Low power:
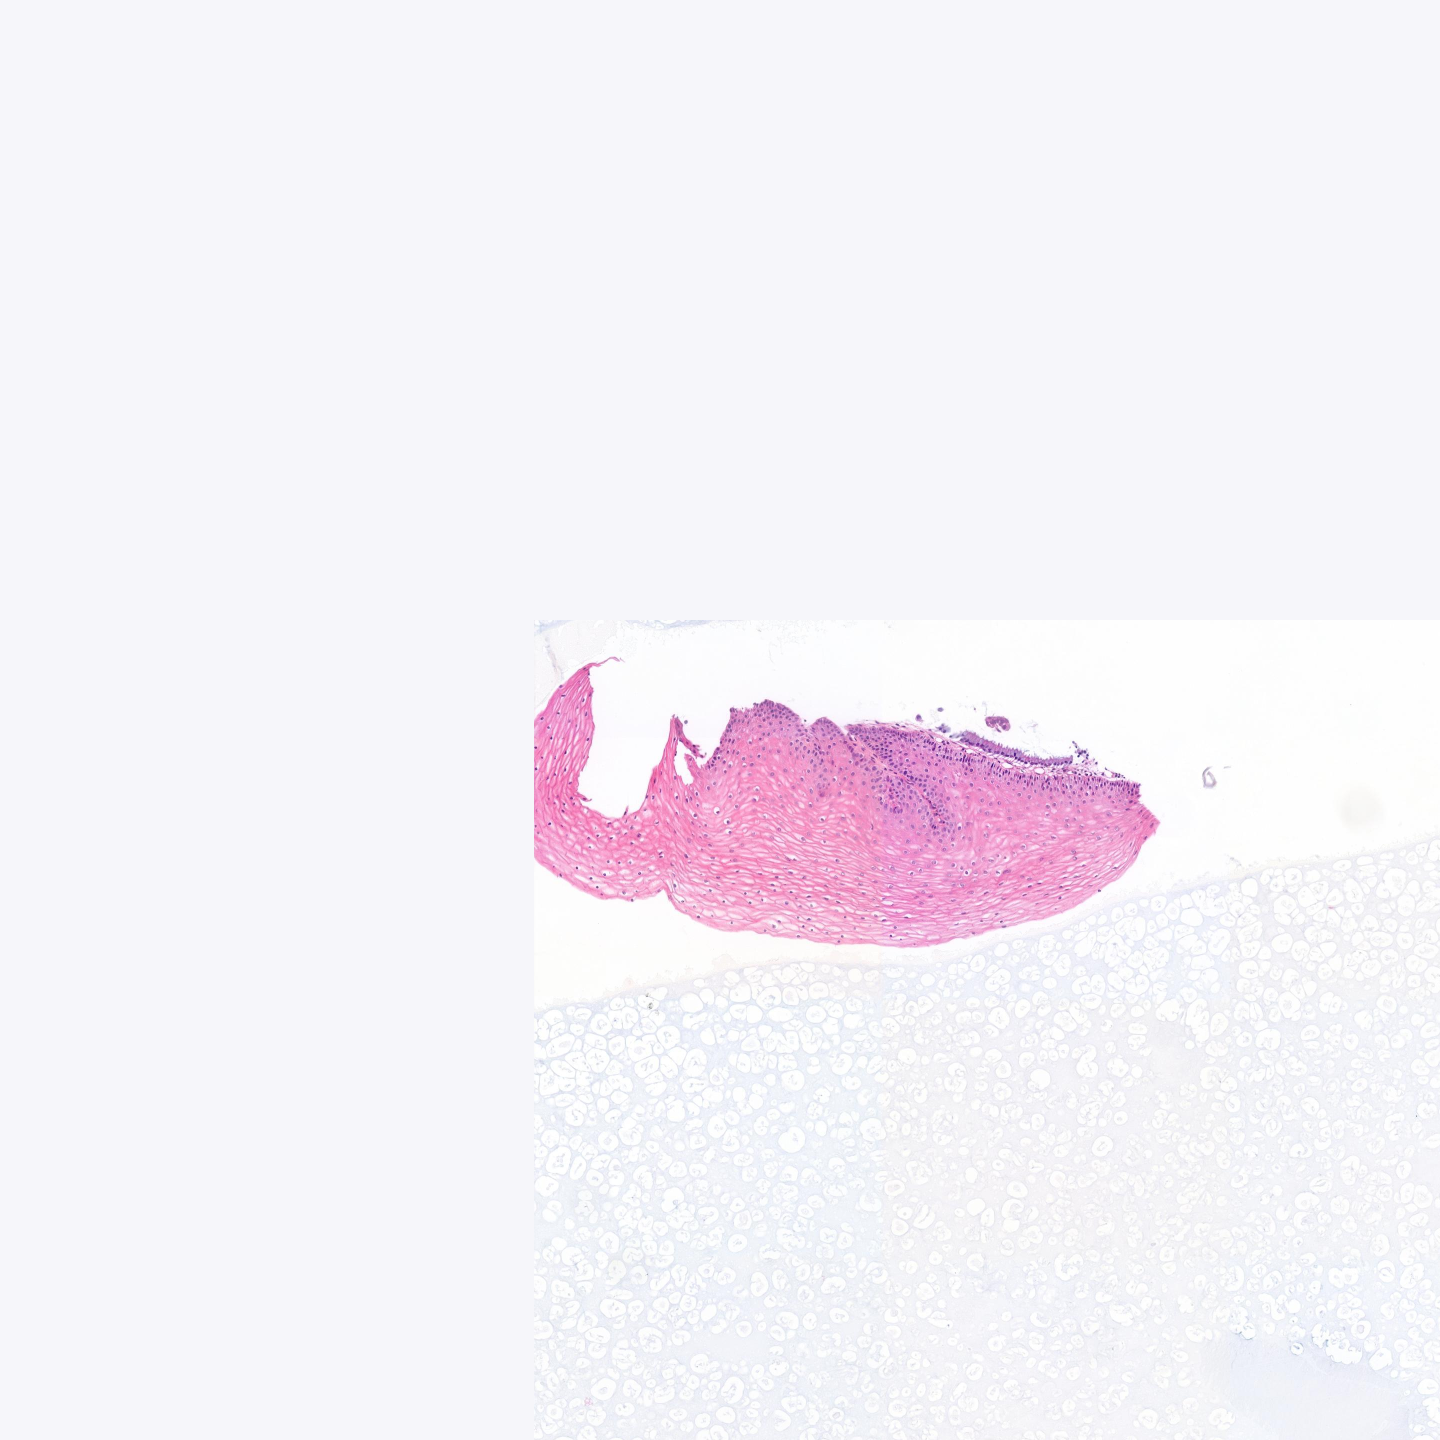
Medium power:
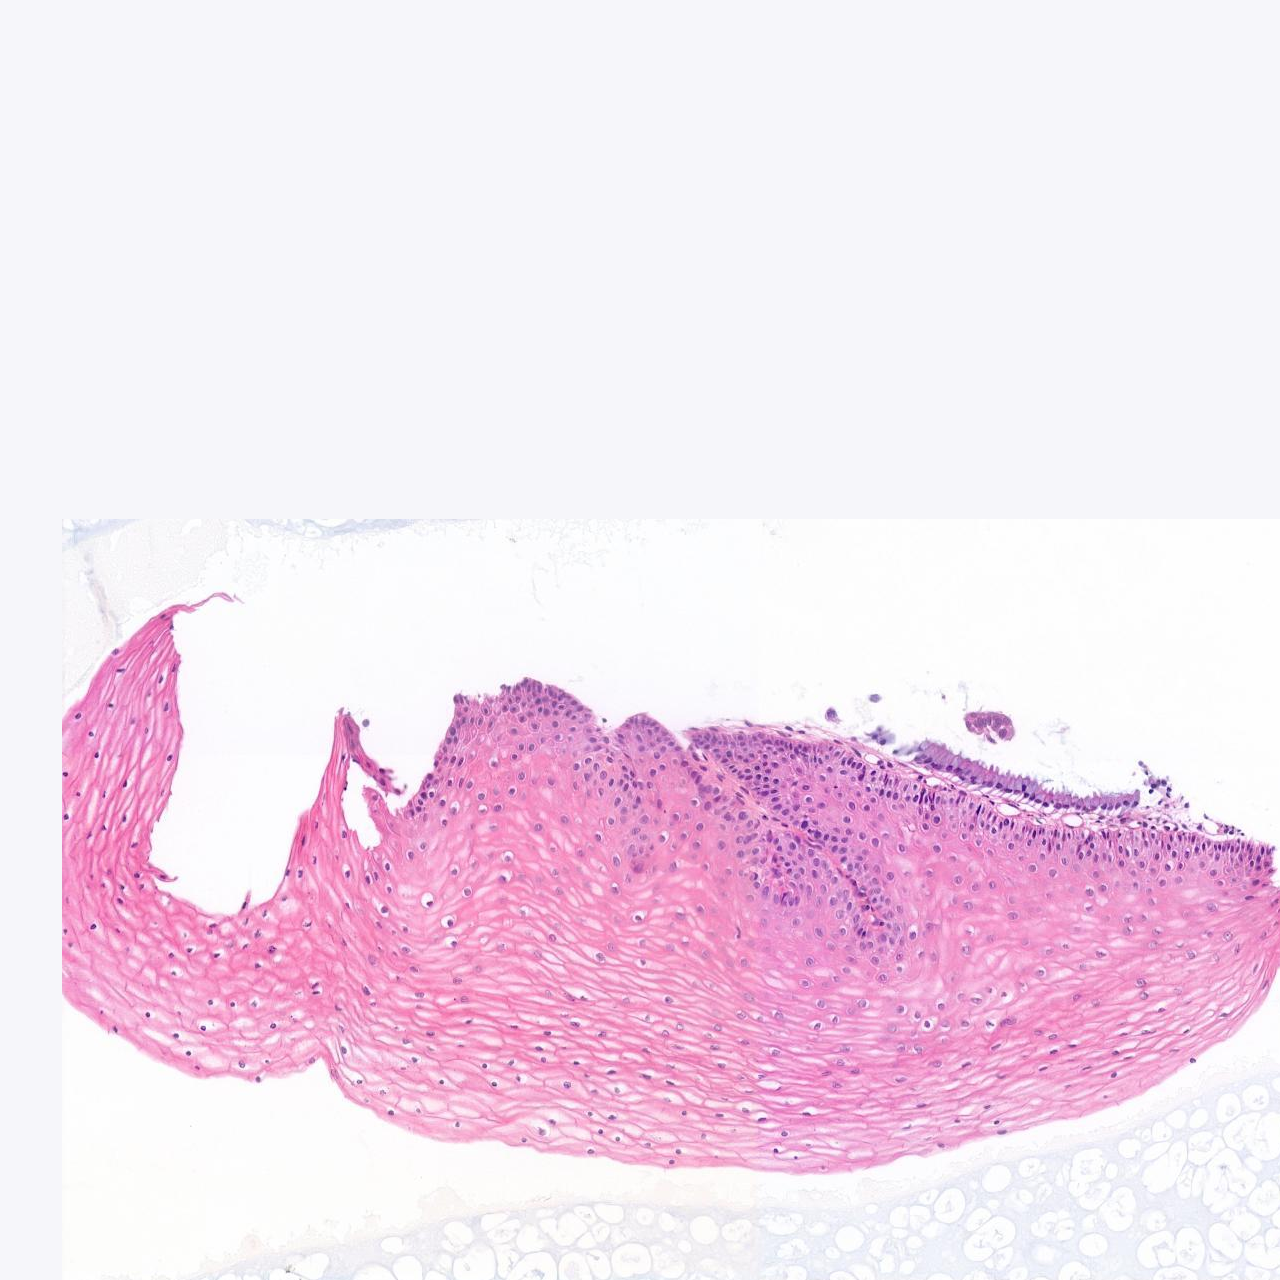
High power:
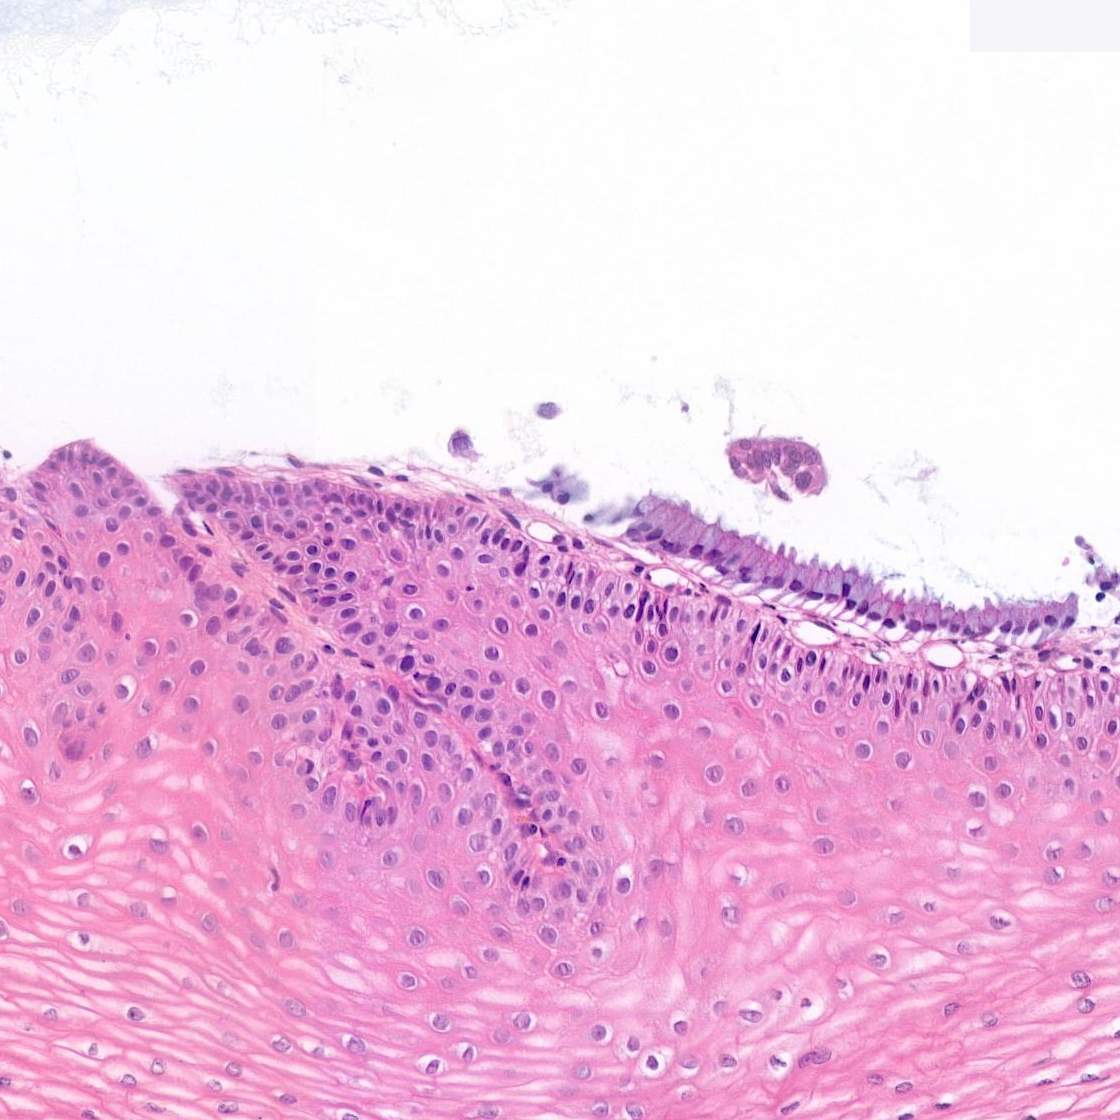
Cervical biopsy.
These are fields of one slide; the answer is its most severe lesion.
Most severe finding on the slide: benign (normal or subnormal).